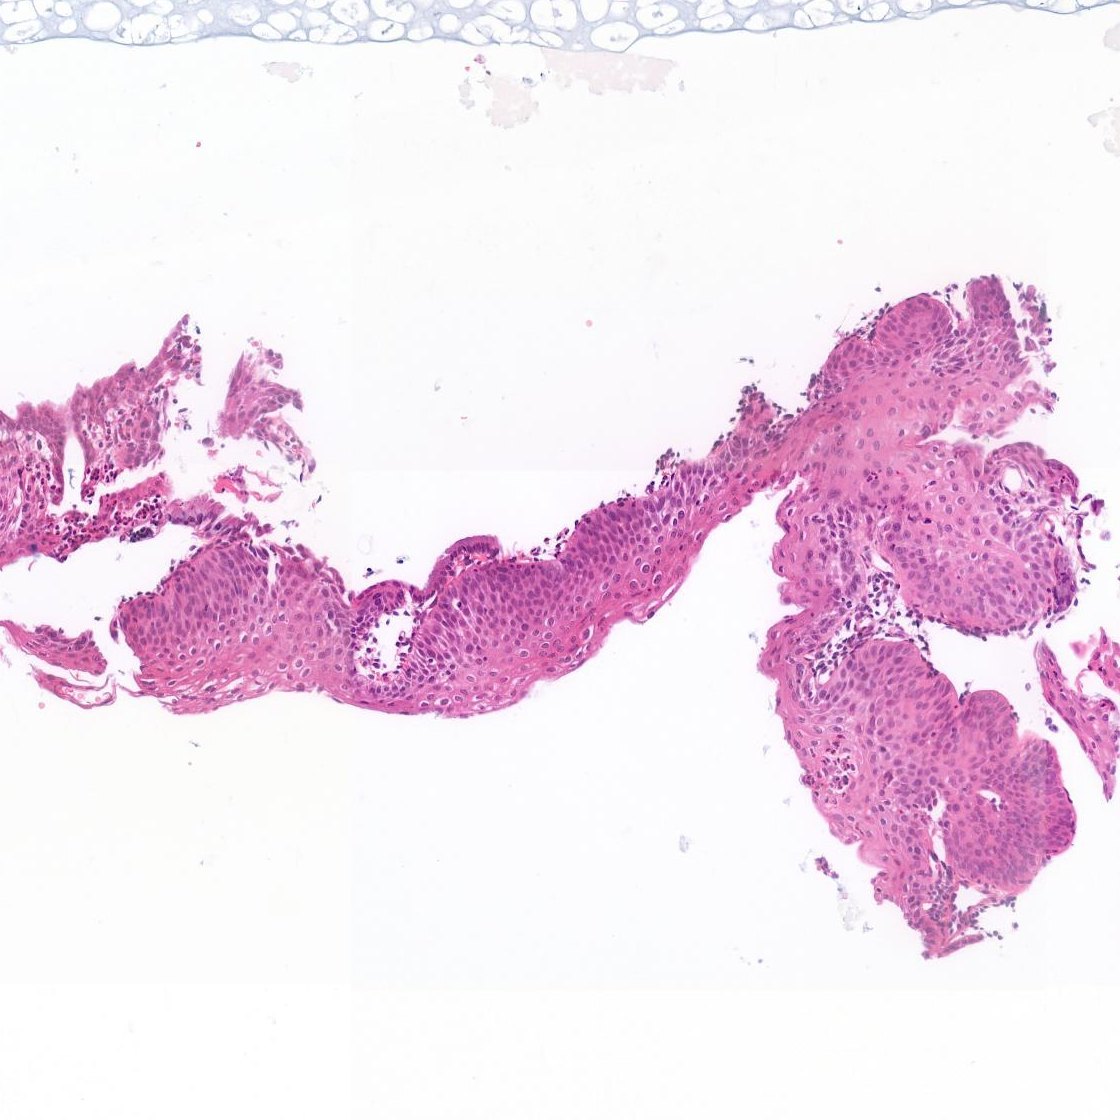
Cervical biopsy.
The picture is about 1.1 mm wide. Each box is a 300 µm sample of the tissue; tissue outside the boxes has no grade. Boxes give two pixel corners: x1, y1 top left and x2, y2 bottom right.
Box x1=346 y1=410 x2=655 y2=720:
LSIL (low-grade squamous intraepithelial lesion).
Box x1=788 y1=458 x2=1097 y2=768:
LSIL (low-grade squamous intraepithelial lesion).
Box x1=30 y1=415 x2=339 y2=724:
LSIL (low-grade squamous intraepithelial lesion).